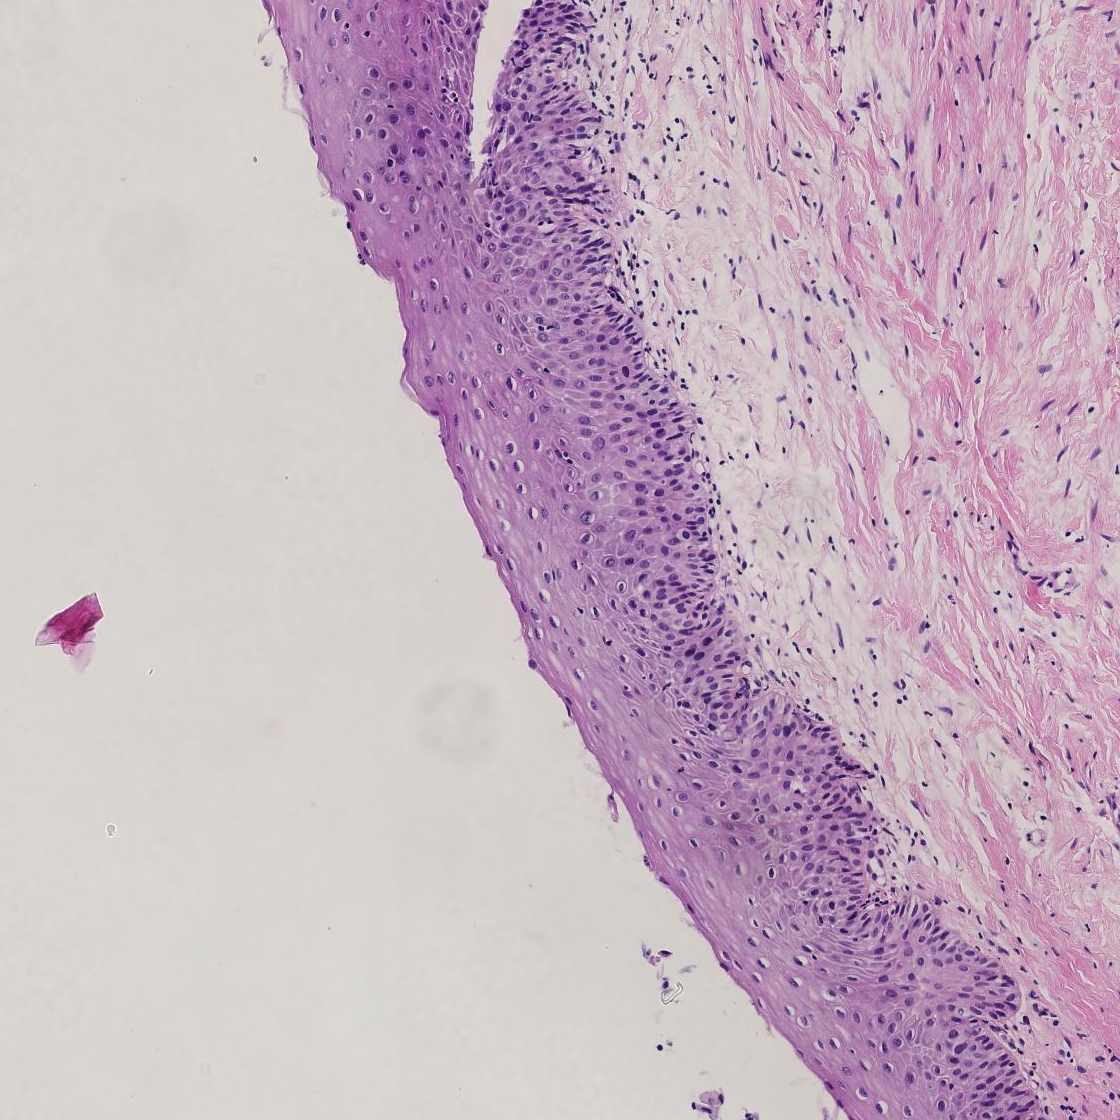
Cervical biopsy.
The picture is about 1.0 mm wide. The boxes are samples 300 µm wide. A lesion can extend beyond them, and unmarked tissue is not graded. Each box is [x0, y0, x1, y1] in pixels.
Benign (normal or subnormal): [491, 170, 823, 501]; [771, 714, 1103, 1045]